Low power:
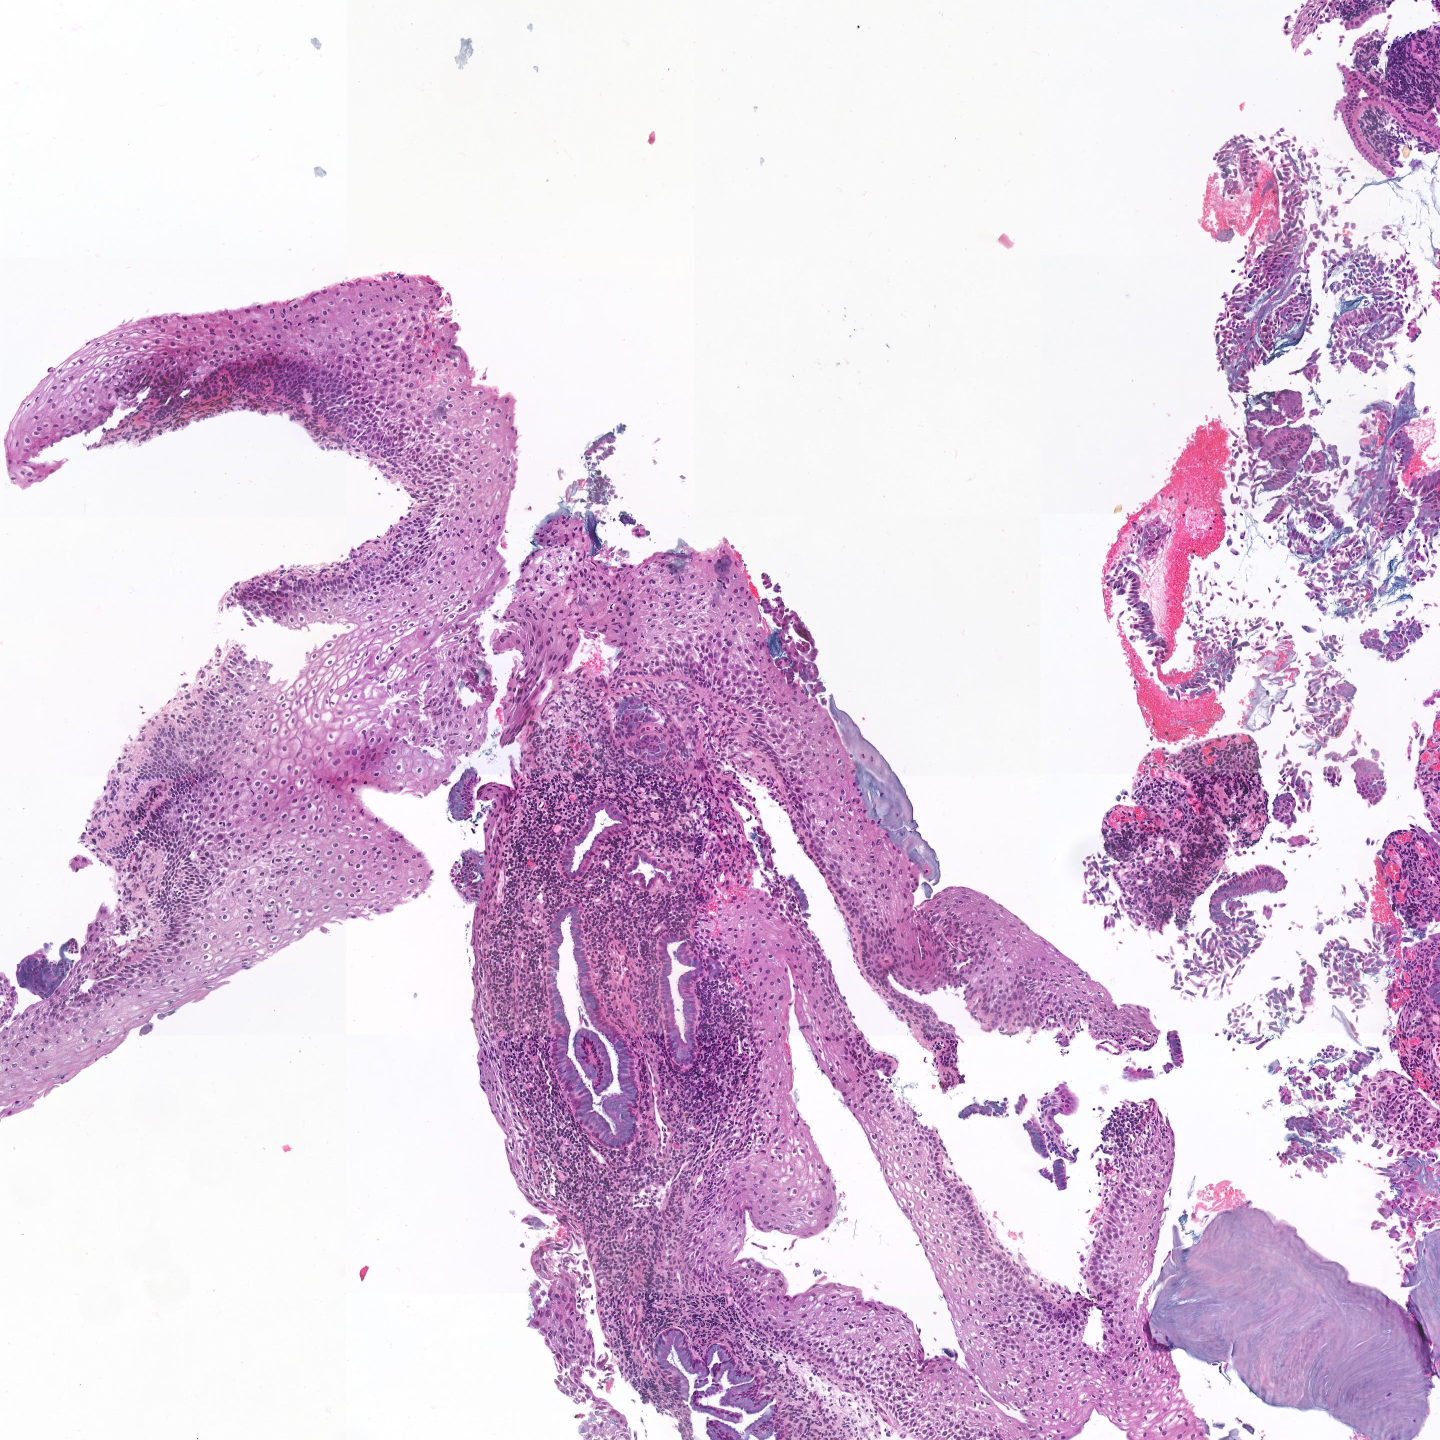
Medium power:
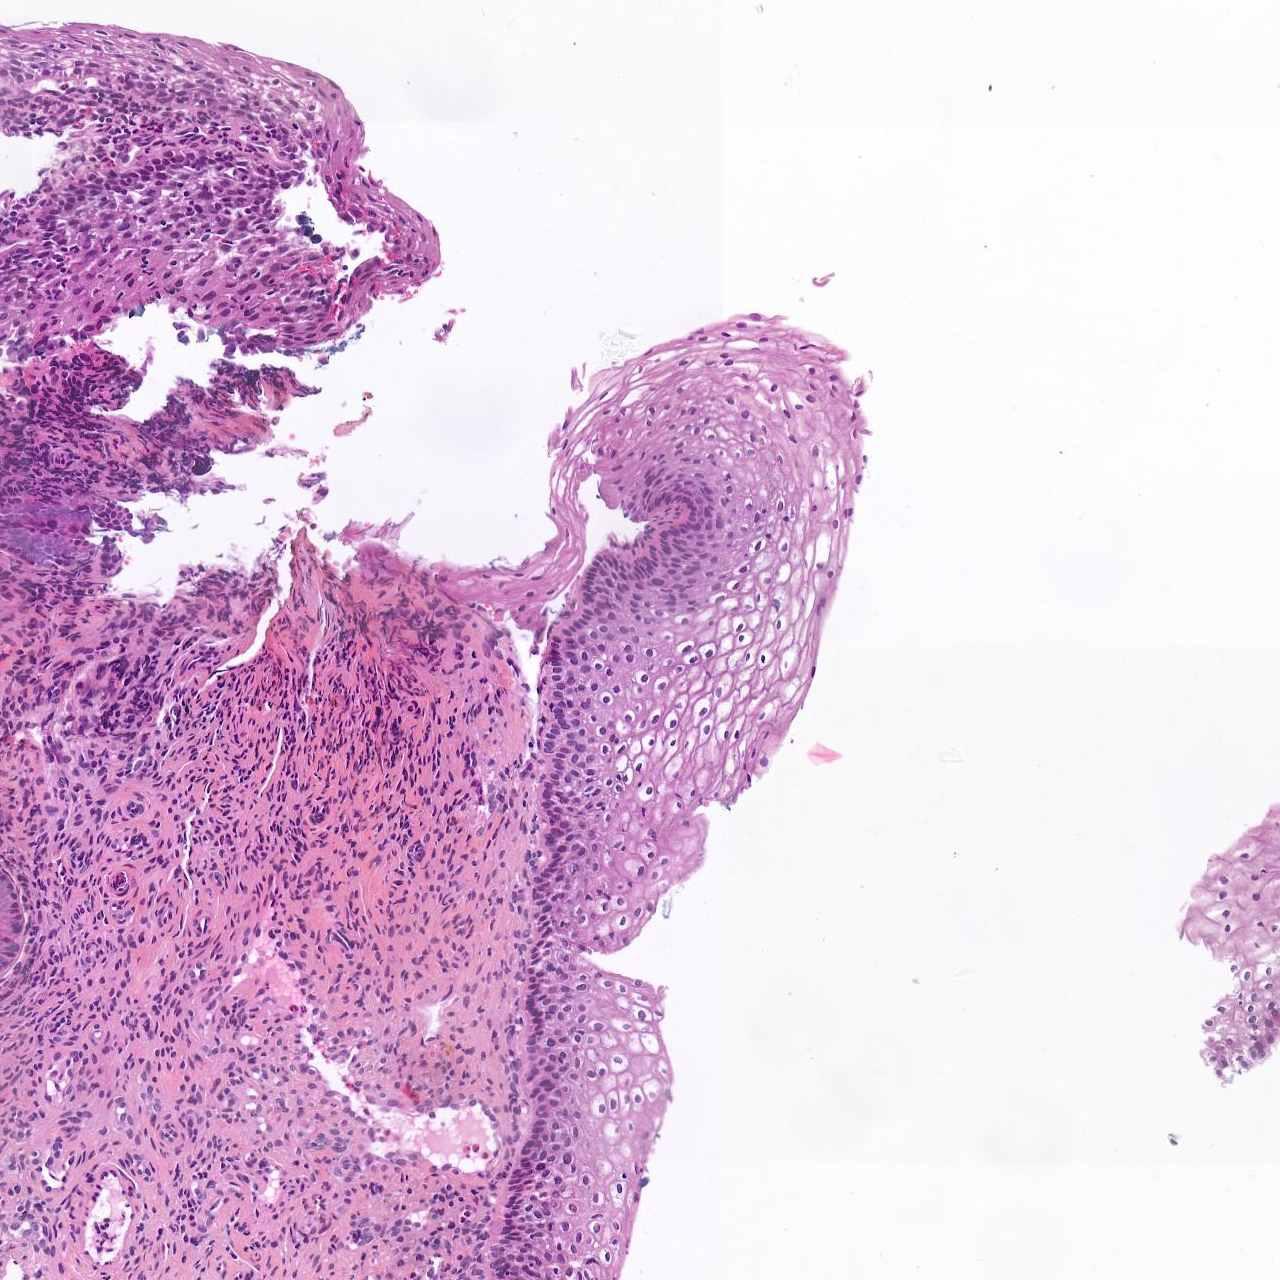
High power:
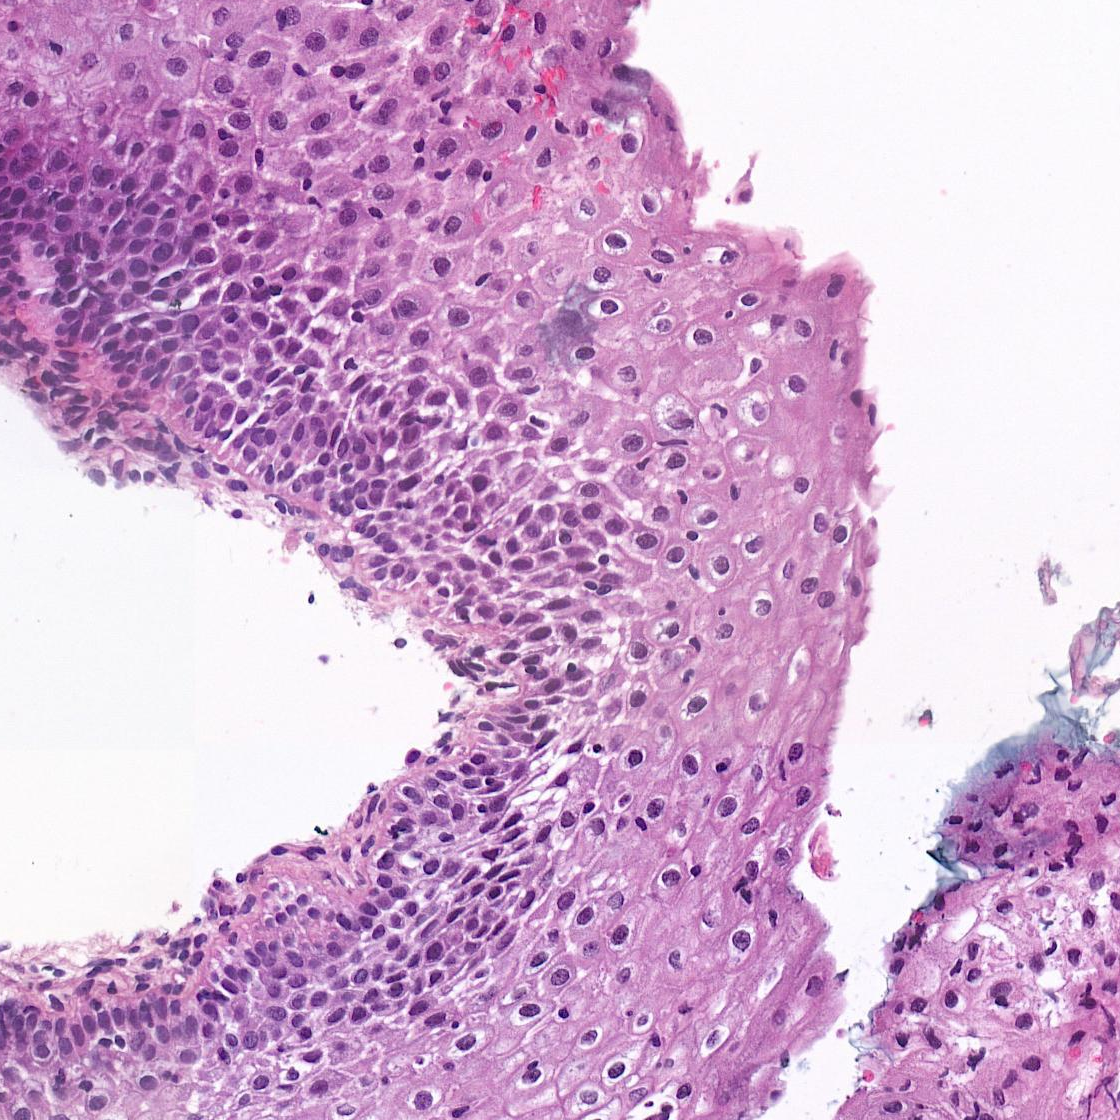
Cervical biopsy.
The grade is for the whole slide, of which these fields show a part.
Slide grade: benign (normal or subnormal).